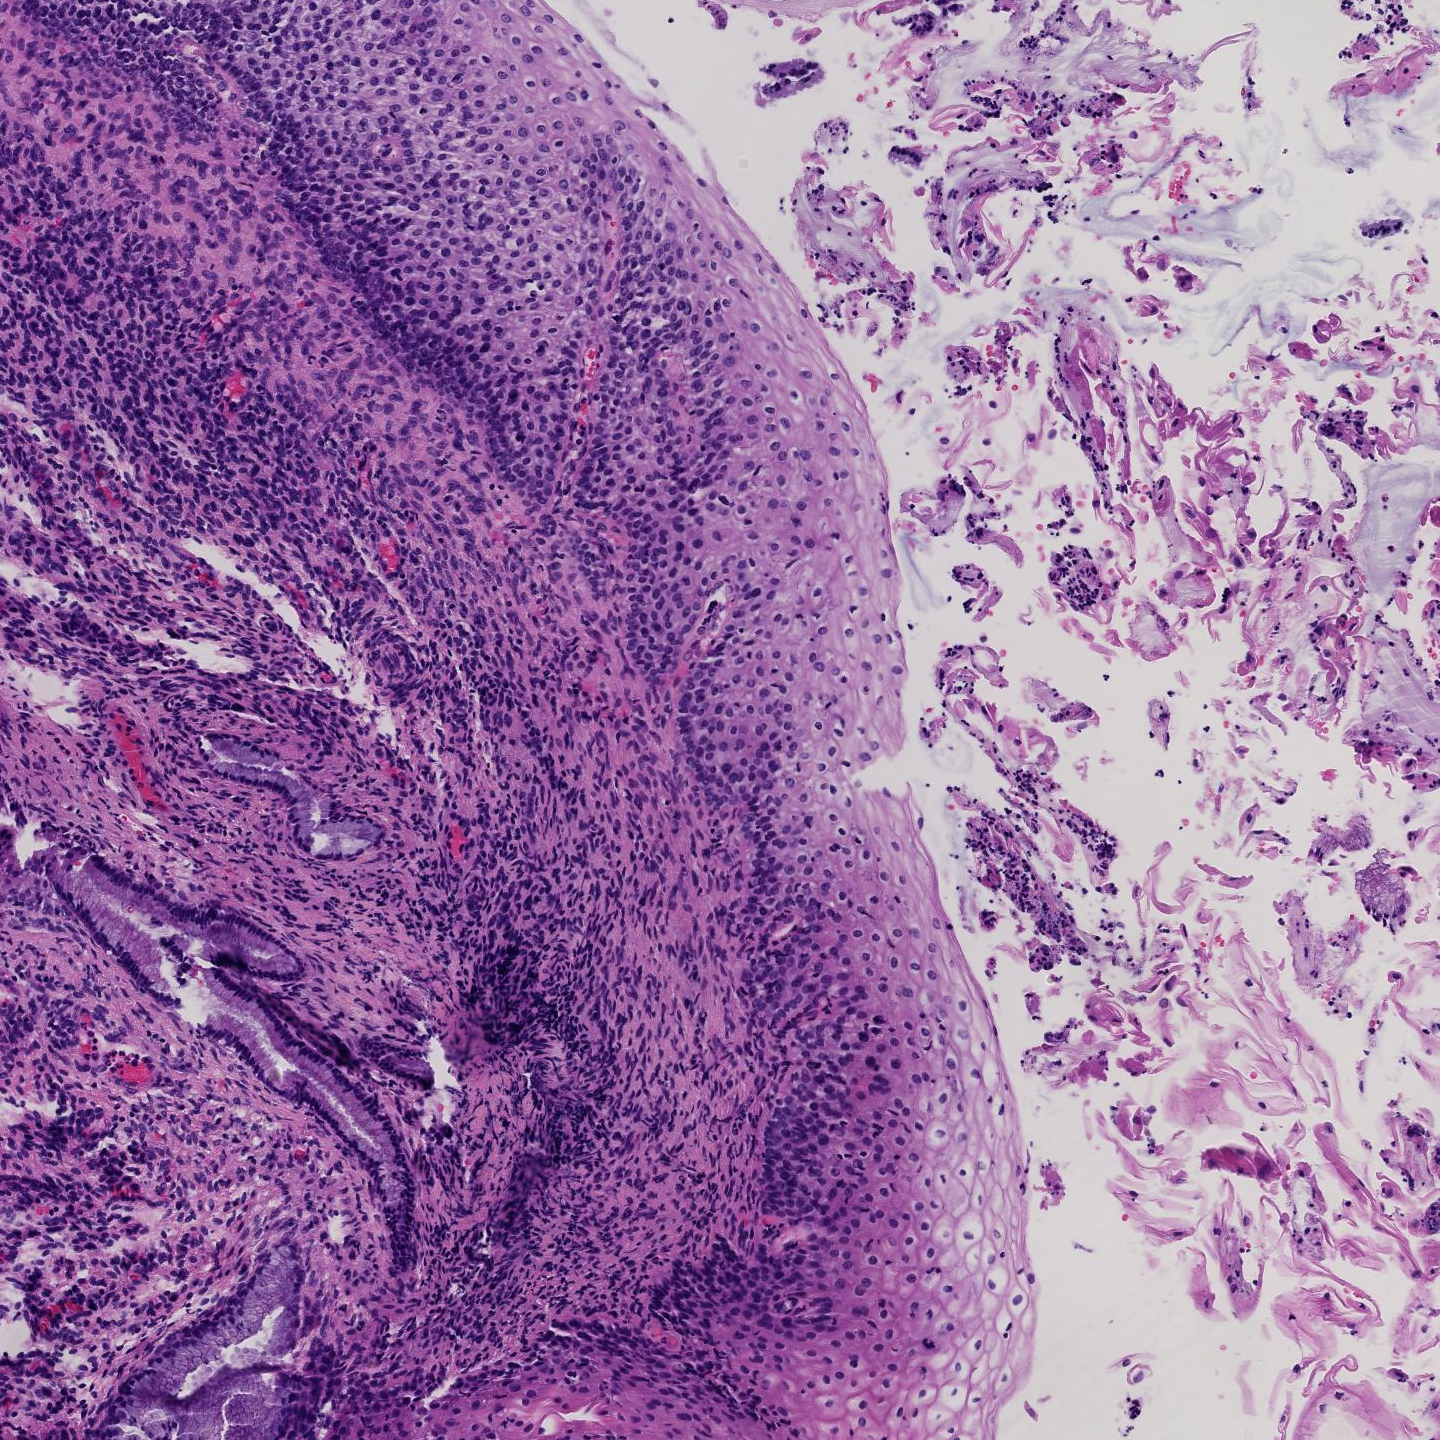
Cervical biopsy.
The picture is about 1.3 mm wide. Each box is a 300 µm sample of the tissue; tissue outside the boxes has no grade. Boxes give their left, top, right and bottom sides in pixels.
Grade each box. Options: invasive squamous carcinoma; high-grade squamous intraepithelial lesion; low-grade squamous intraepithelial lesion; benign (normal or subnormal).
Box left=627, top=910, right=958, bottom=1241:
Benign (normal or subnormal).
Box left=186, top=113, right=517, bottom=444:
Benign (normal or subnormal).